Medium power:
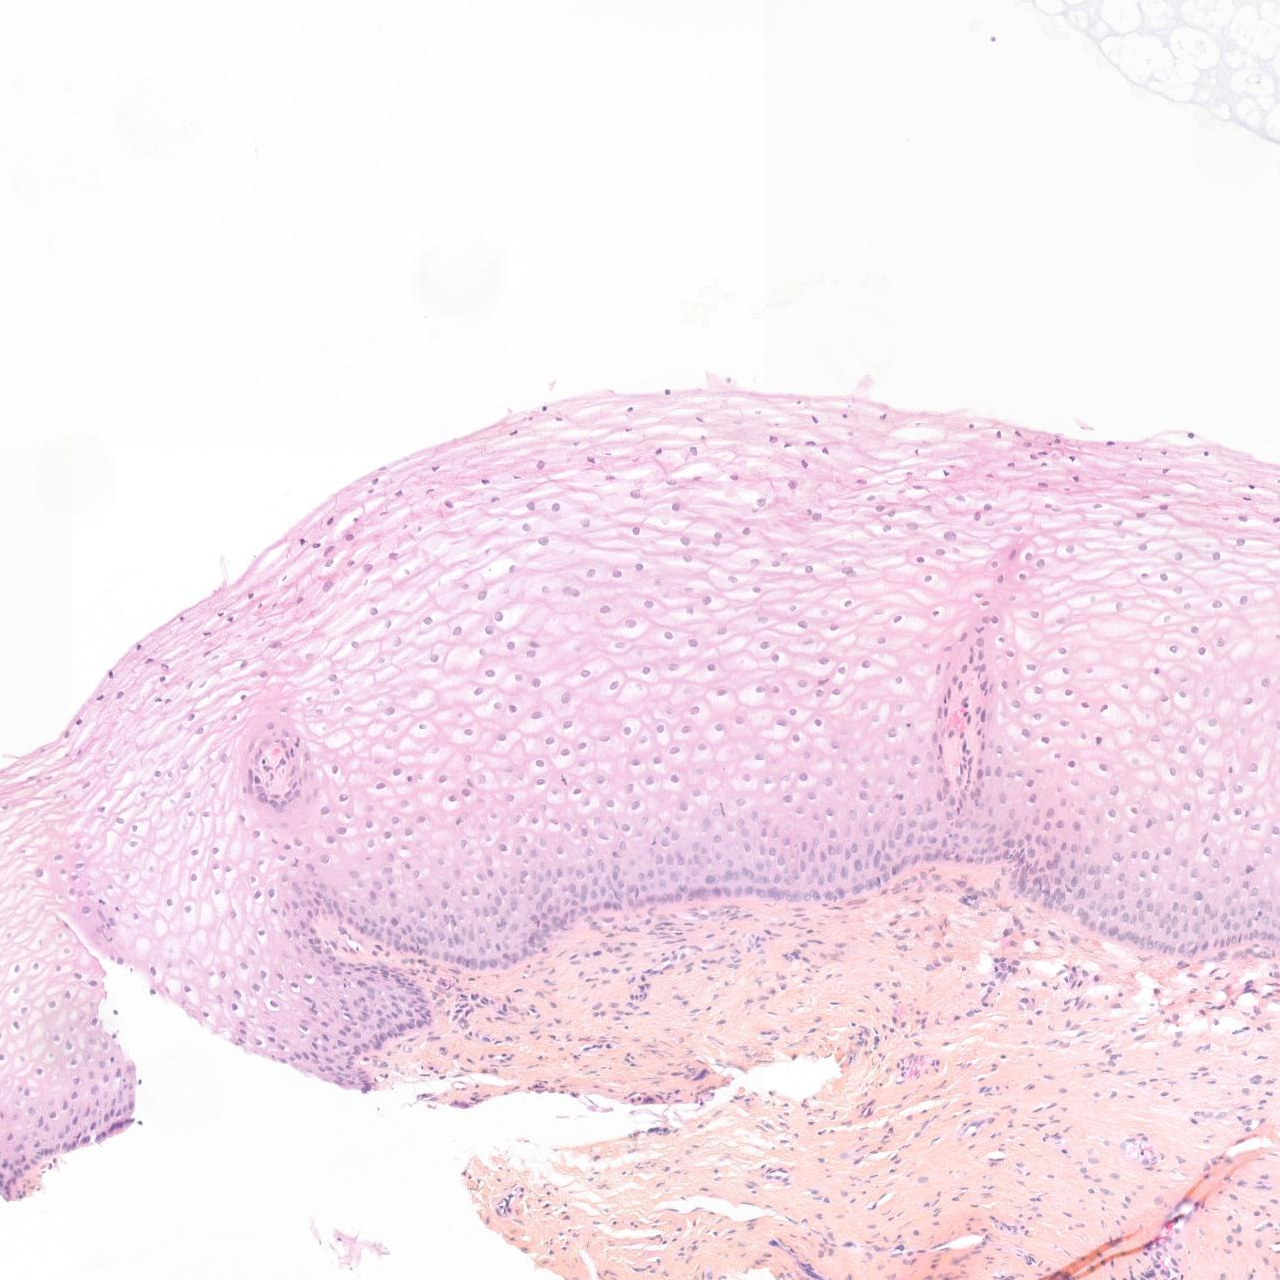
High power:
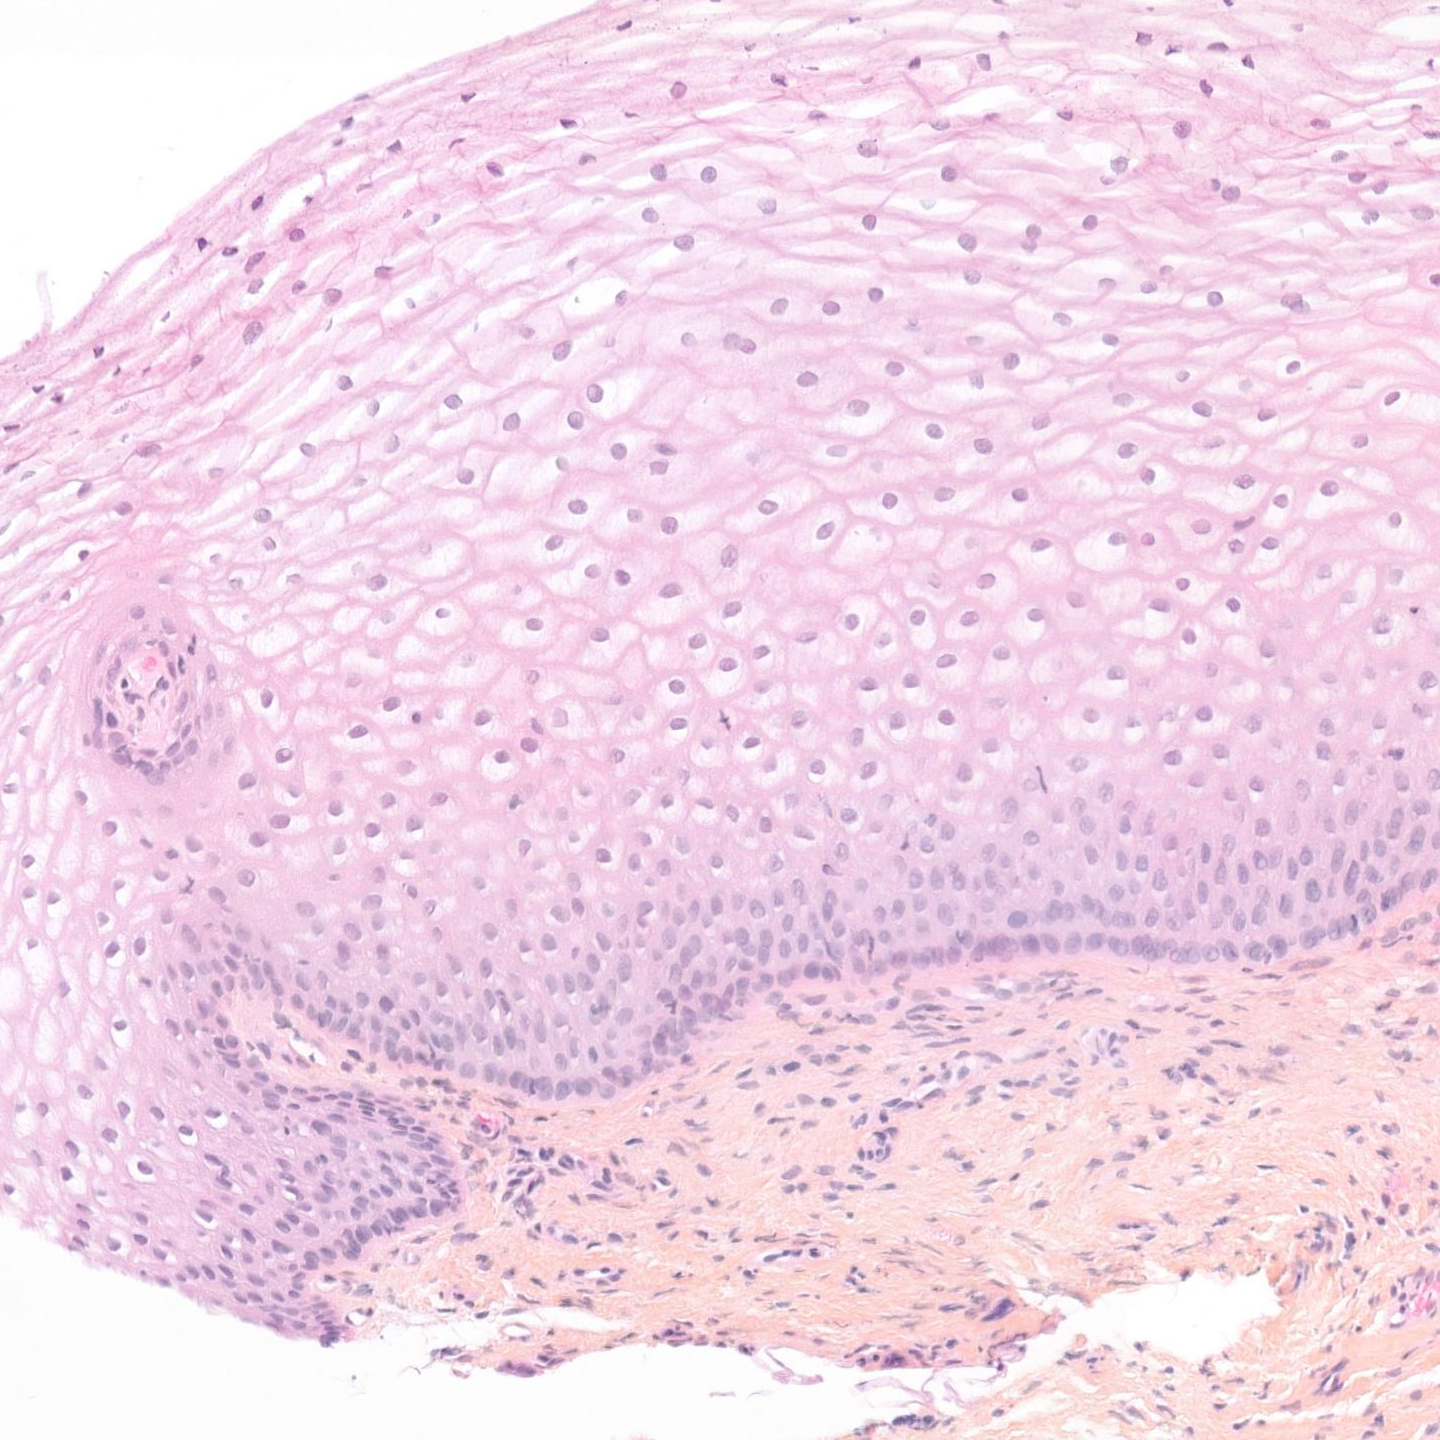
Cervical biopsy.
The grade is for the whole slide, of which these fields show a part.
Most severe finding on the slide: benign (normal or subnormal).